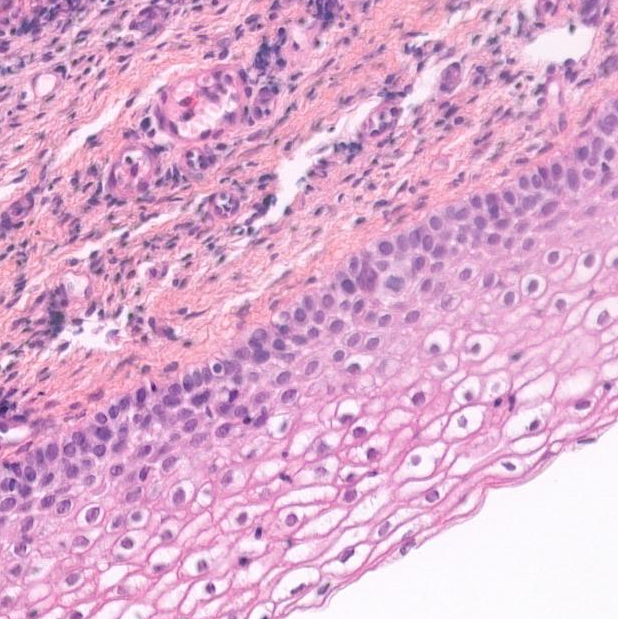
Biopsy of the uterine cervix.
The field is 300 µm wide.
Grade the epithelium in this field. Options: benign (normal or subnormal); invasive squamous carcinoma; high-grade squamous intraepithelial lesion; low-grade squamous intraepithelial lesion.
Benign (normal or subnormal).